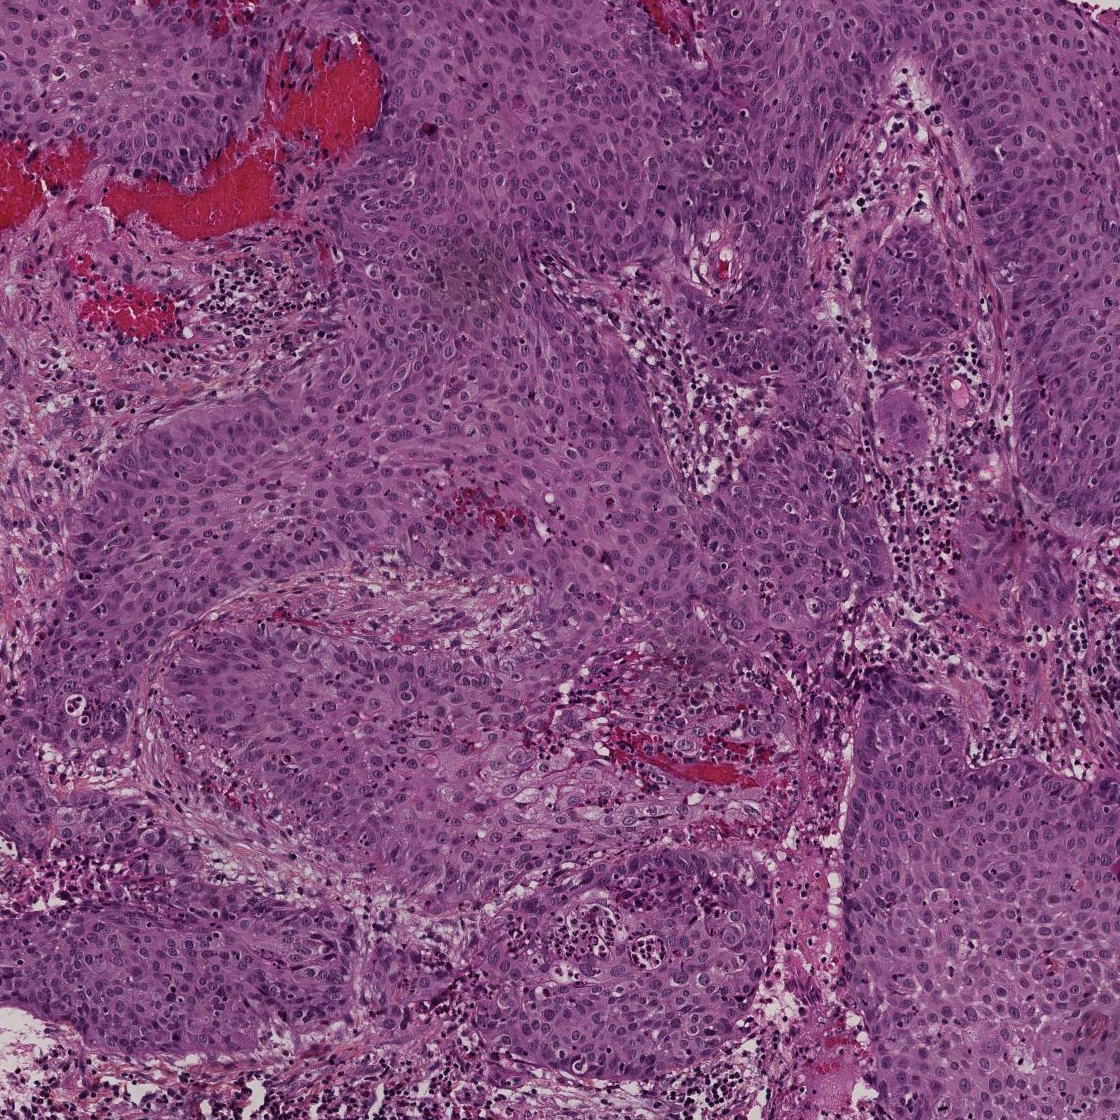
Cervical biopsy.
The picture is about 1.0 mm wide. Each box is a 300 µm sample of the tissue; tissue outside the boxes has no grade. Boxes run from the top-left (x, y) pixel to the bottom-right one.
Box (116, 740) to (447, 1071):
Invasive squamous carcinoma.
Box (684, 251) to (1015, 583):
Invasive squamous carcinoma.